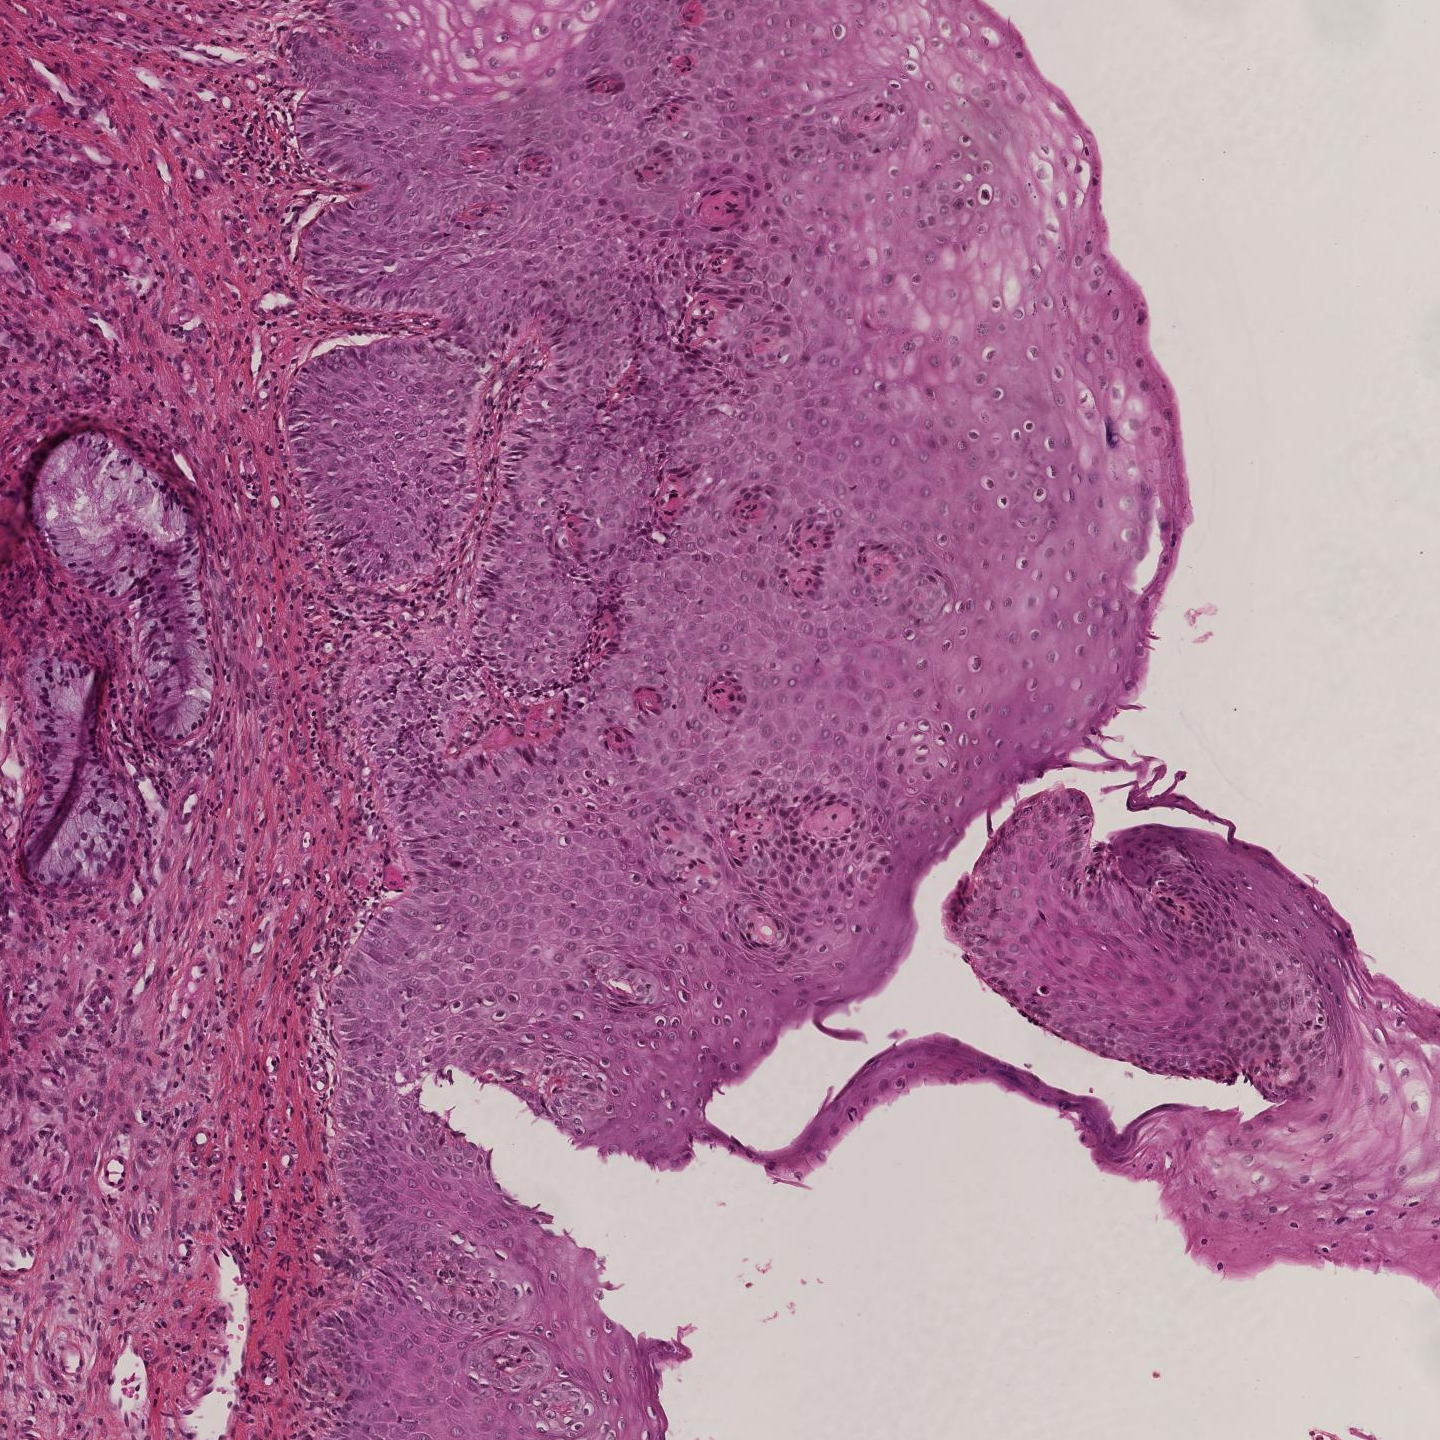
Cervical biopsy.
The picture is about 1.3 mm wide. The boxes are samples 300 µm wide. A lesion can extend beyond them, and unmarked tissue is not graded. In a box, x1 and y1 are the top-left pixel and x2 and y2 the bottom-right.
Low-grade squamous intraepithelial lesion: x1=610 y1=10 x2=941 y2=341; x1=738 y1=471 x2=1069 y2=803